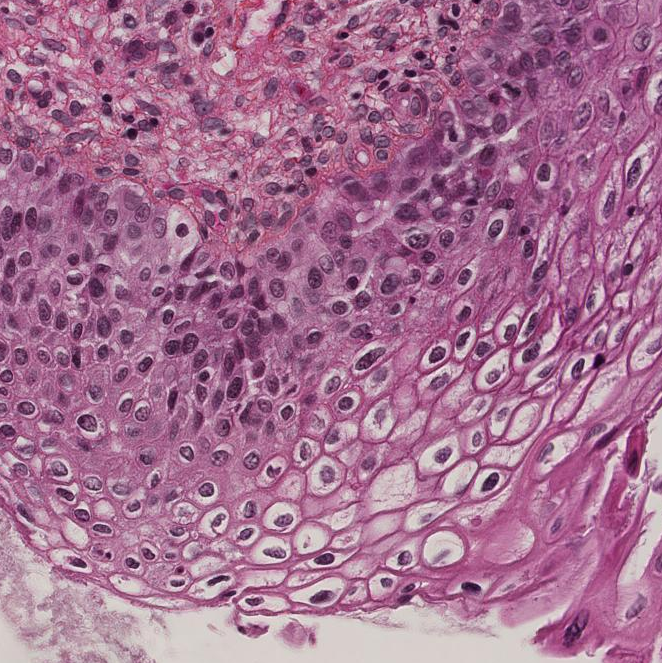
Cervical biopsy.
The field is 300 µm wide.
Low-grade squamous intraepithelial lesion.